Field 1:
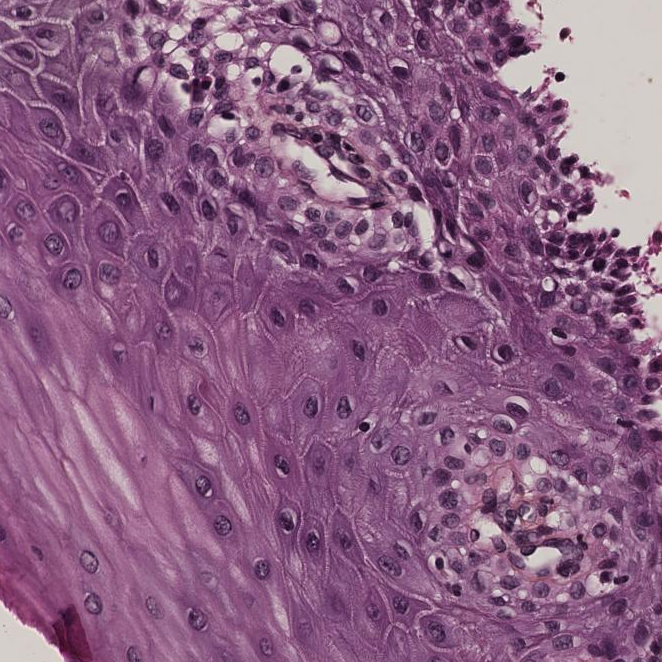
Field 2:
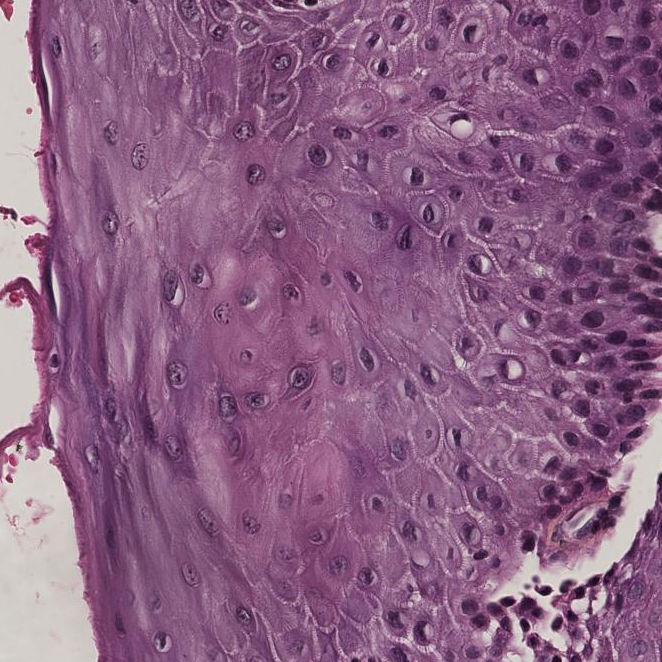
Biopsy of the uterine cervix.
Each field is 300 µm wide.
Field 1: benign.
Field 2: benign.